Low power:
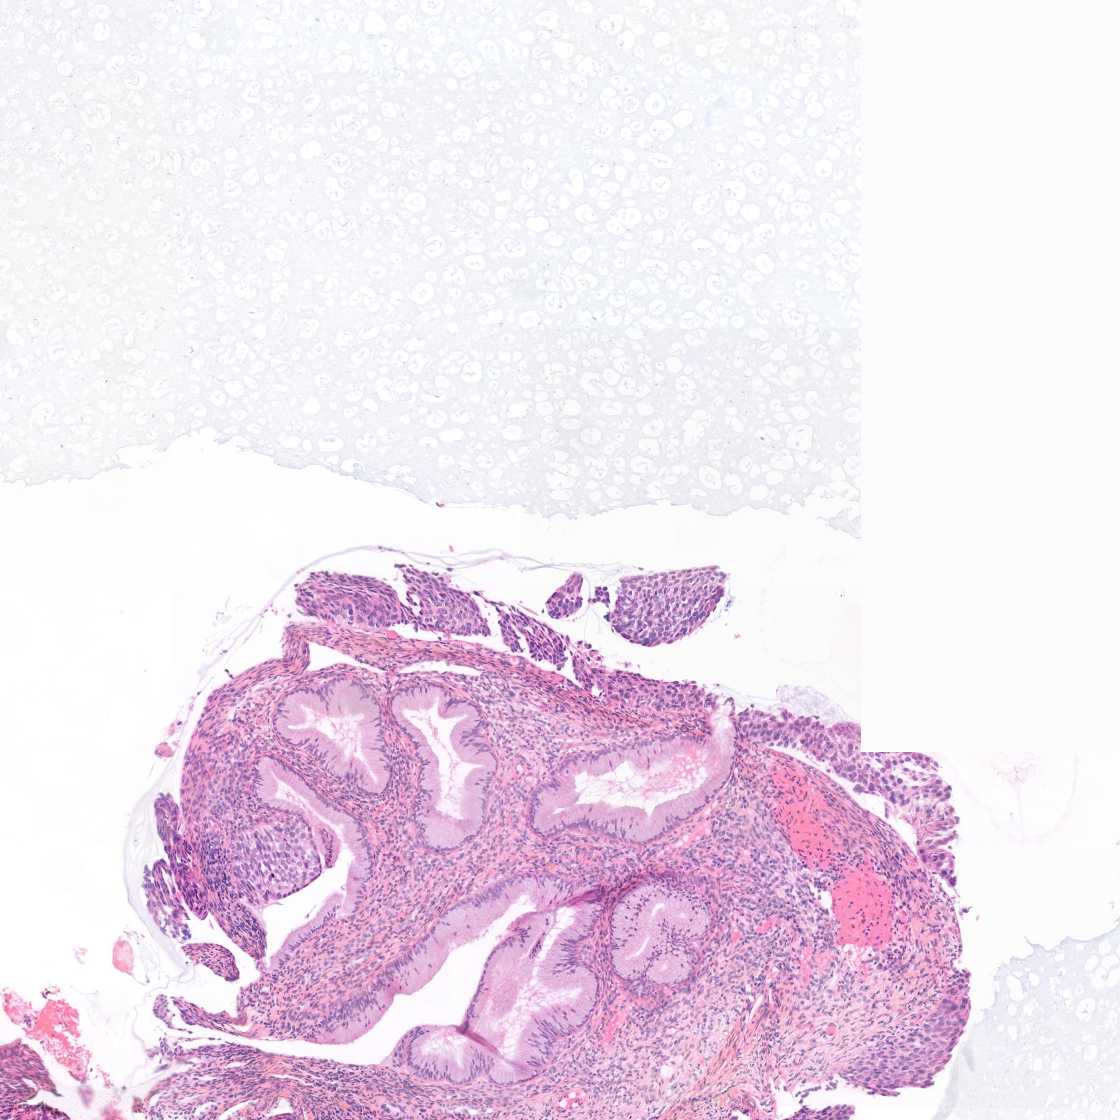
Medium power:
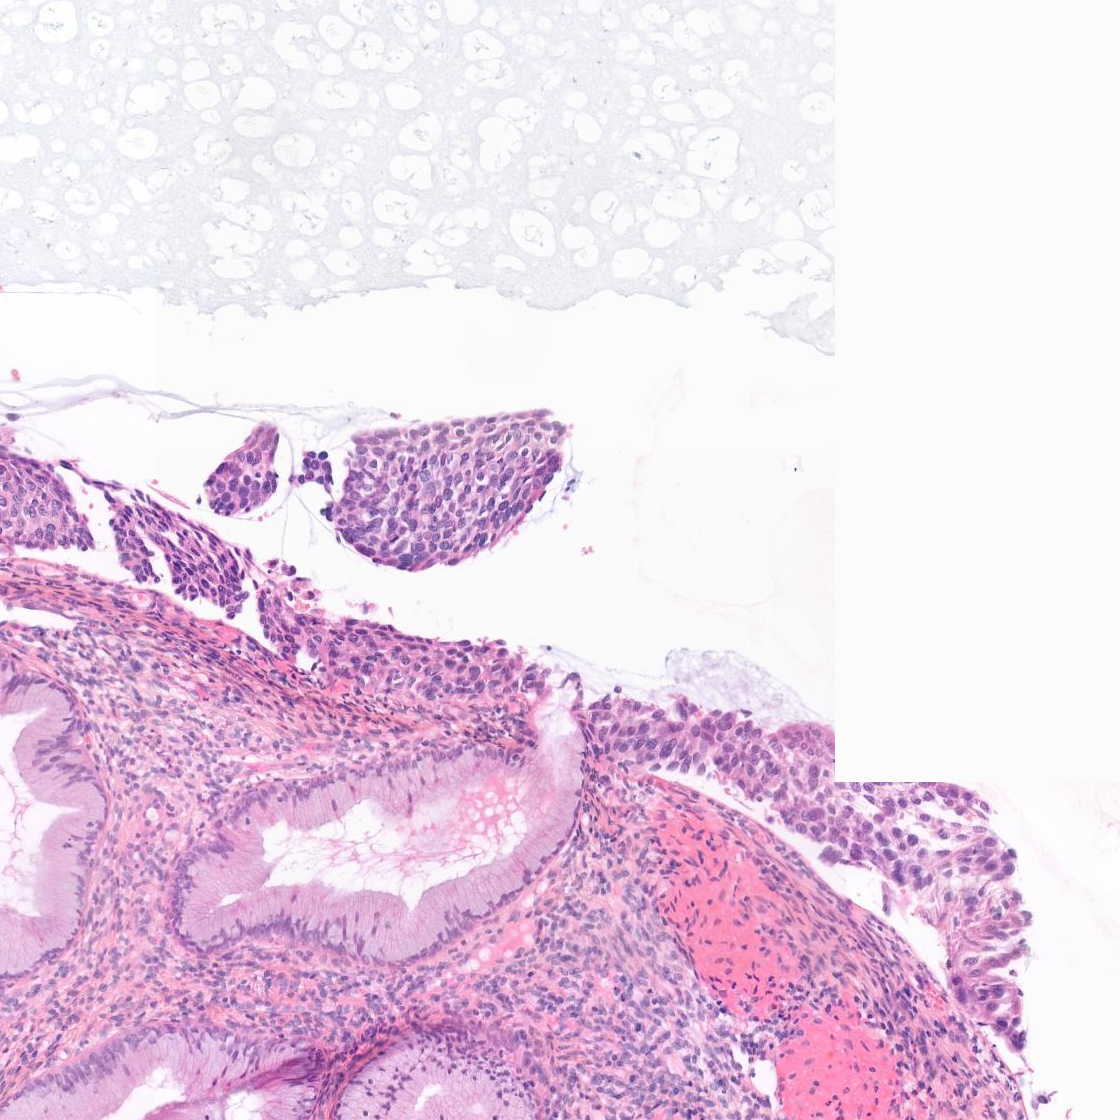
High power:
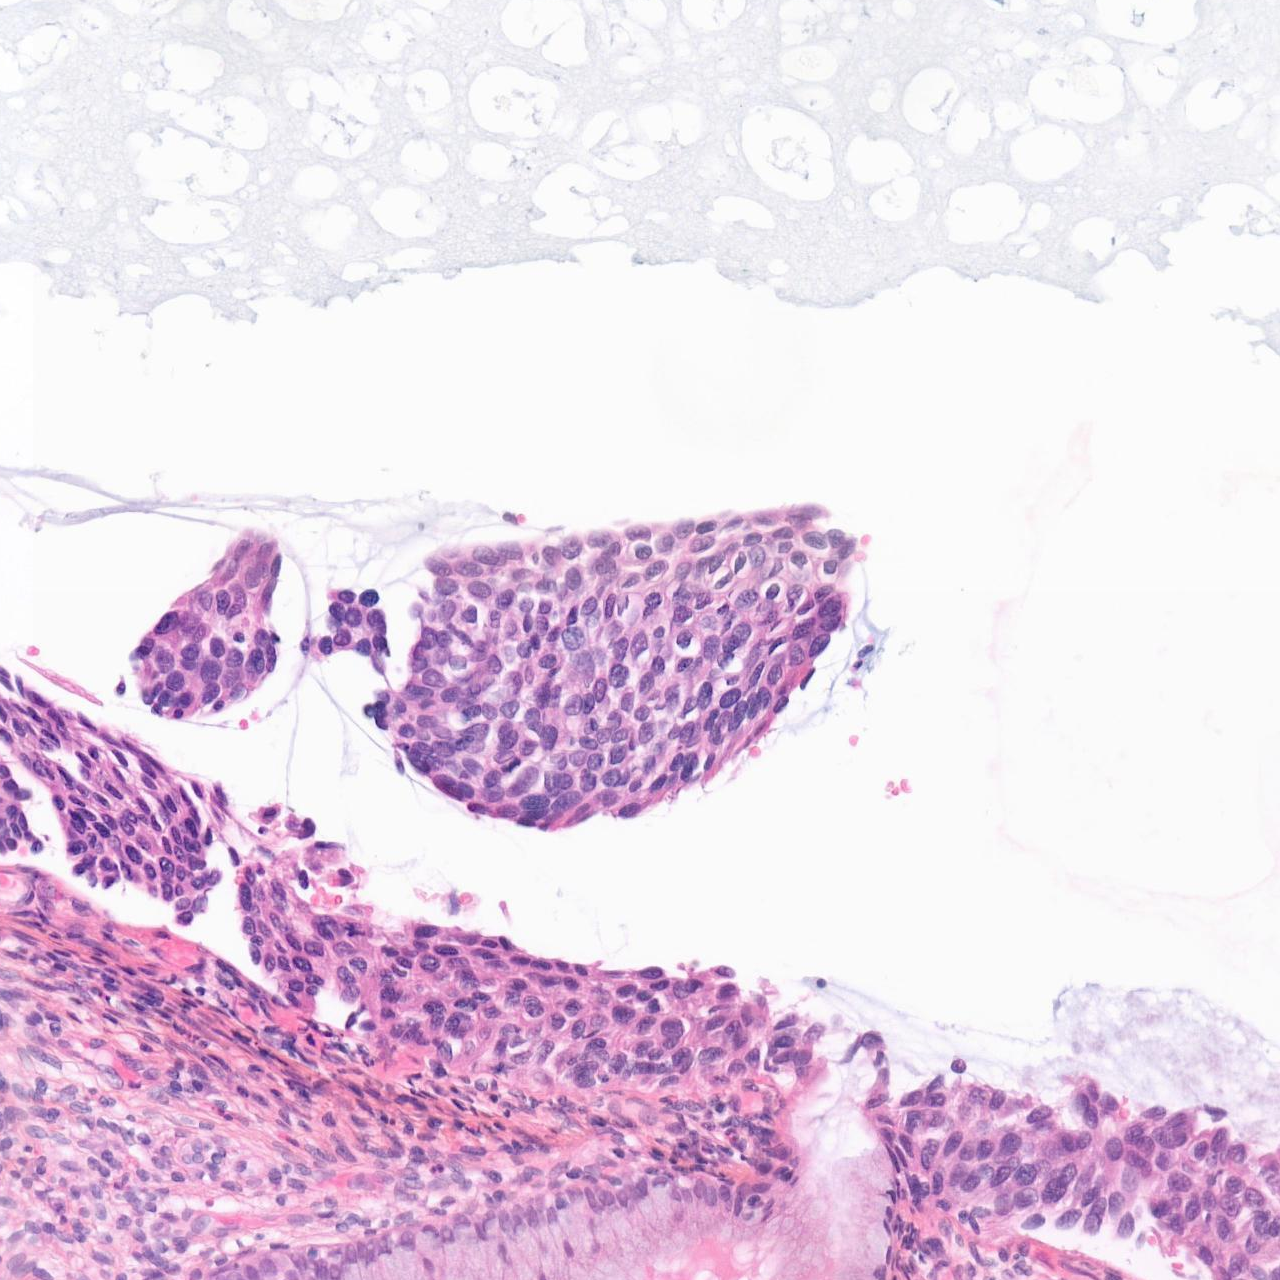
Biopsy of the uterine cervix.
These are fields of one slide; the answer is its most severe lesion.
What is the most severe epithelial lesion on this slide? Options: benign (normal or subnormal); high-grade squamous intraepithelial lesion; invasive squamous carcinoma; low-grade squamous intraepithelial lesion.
High-grade squamous intraepithelial lesion.